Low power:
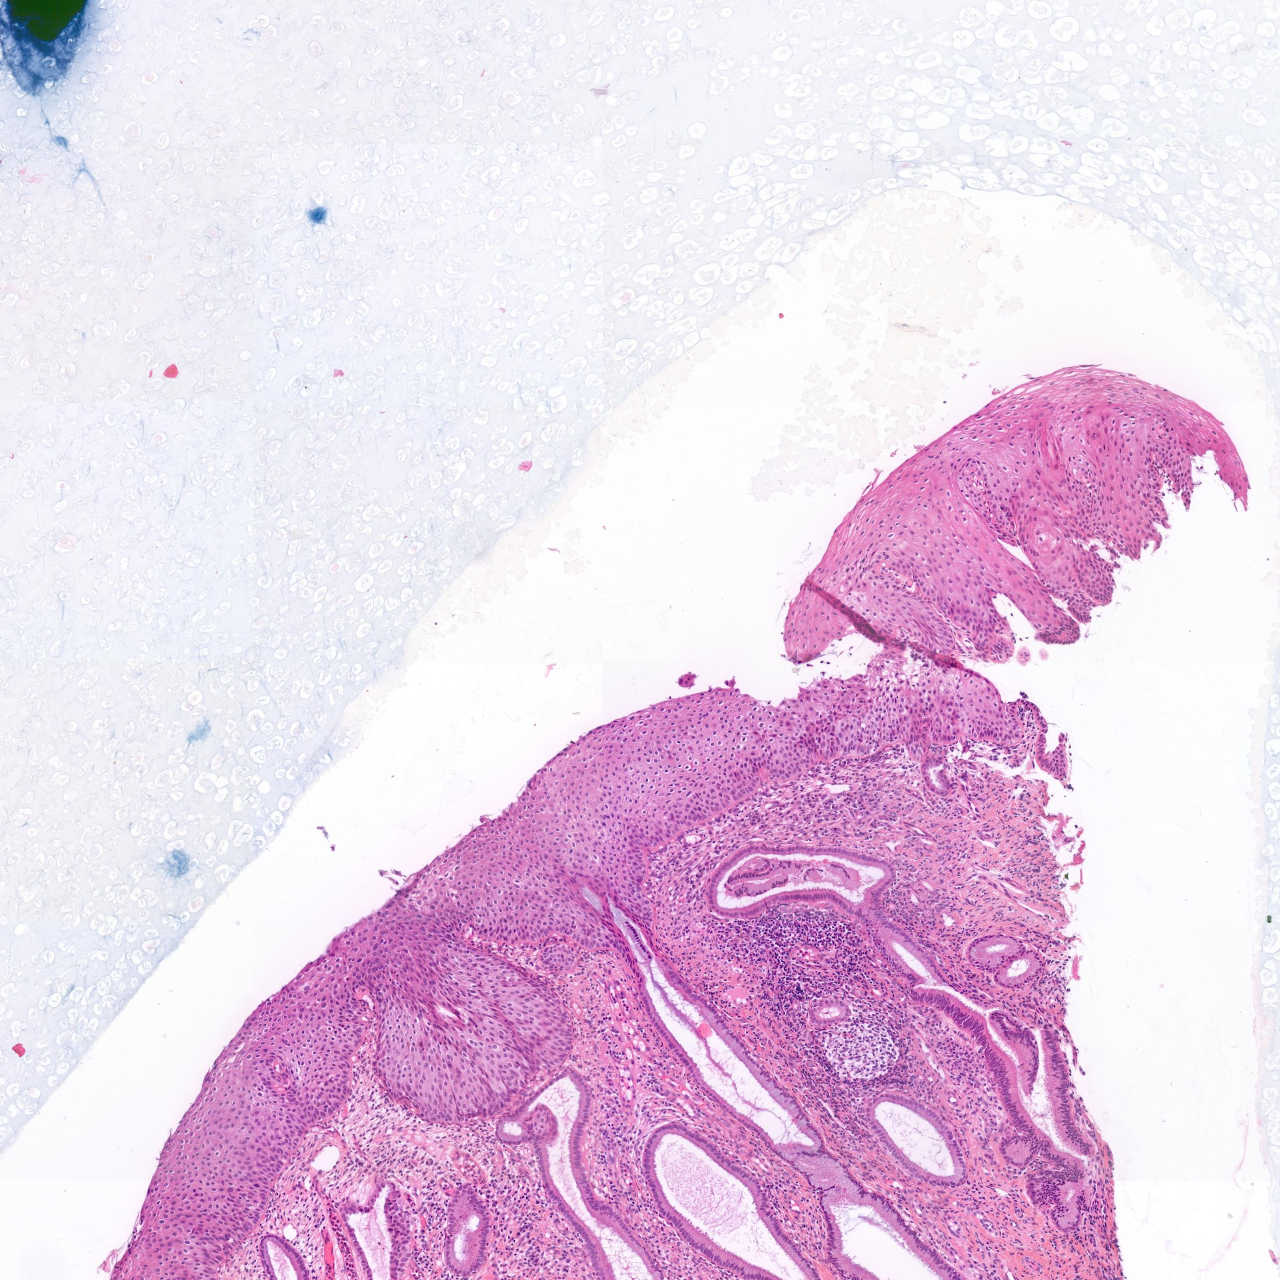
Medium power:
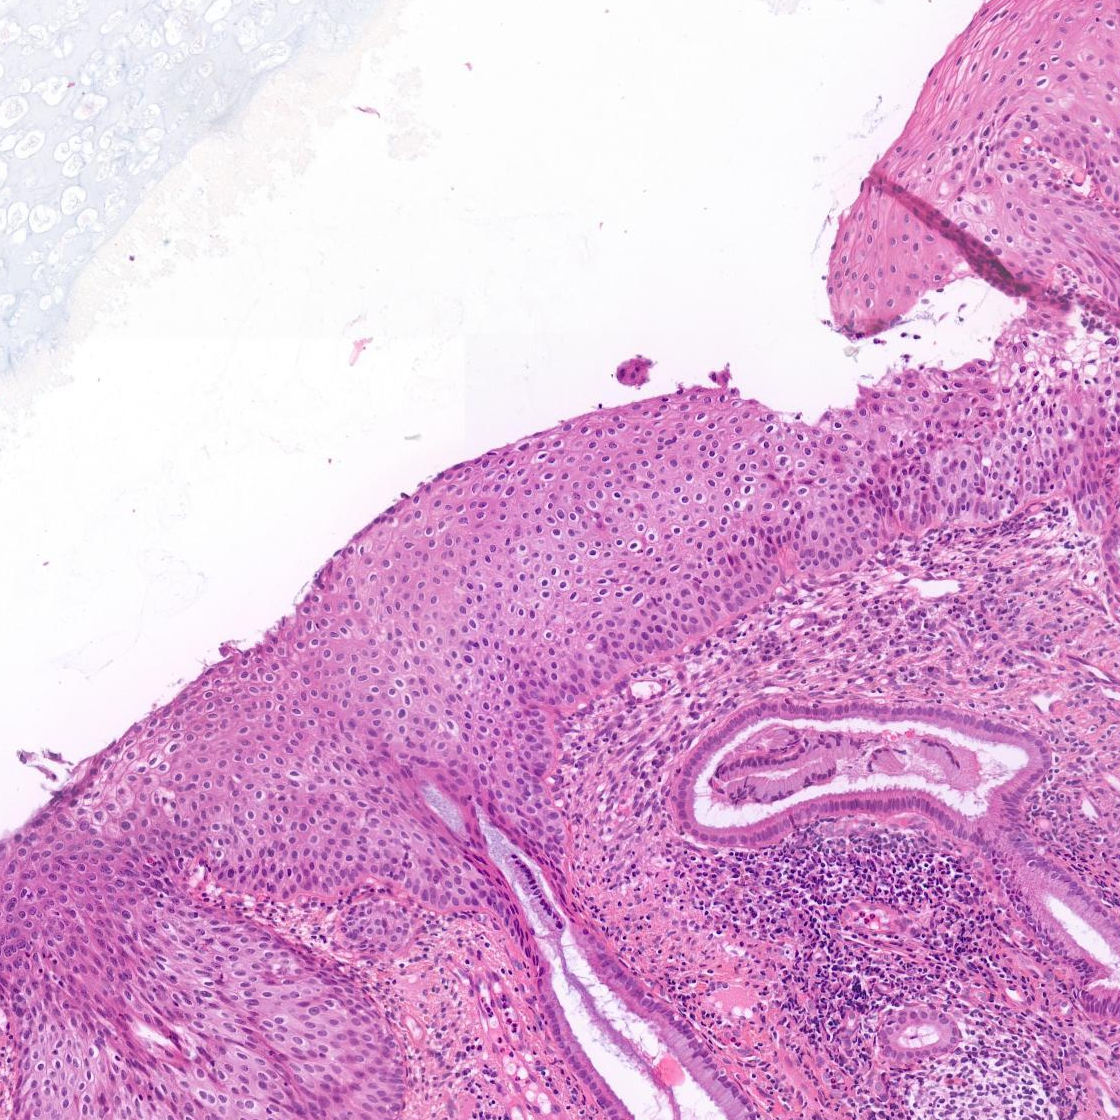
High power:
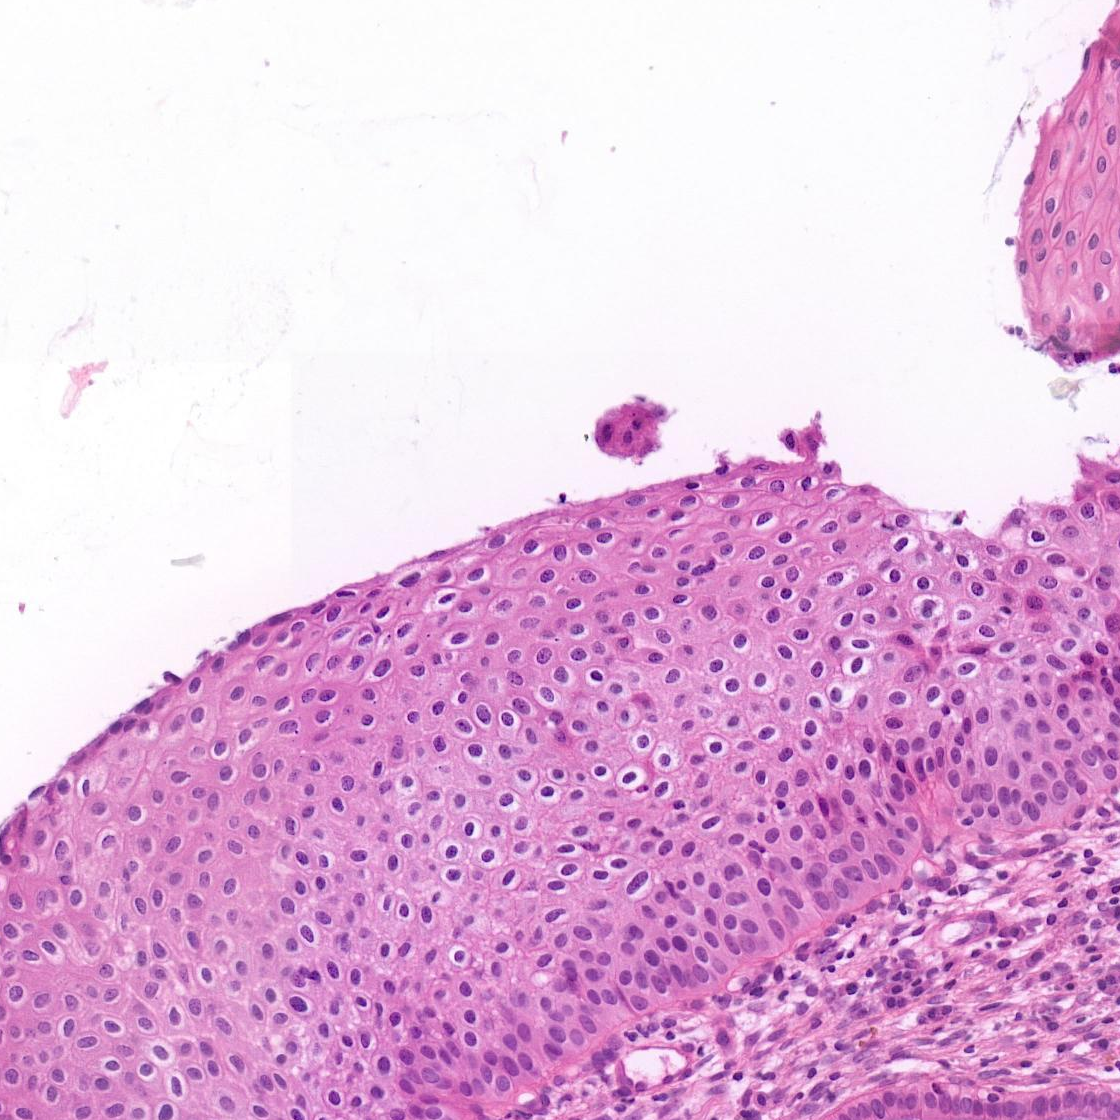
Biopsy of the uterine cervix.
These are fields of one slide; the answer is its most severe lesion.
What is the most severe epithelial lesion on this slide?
Low-grade squamous intraepithelial lesion.